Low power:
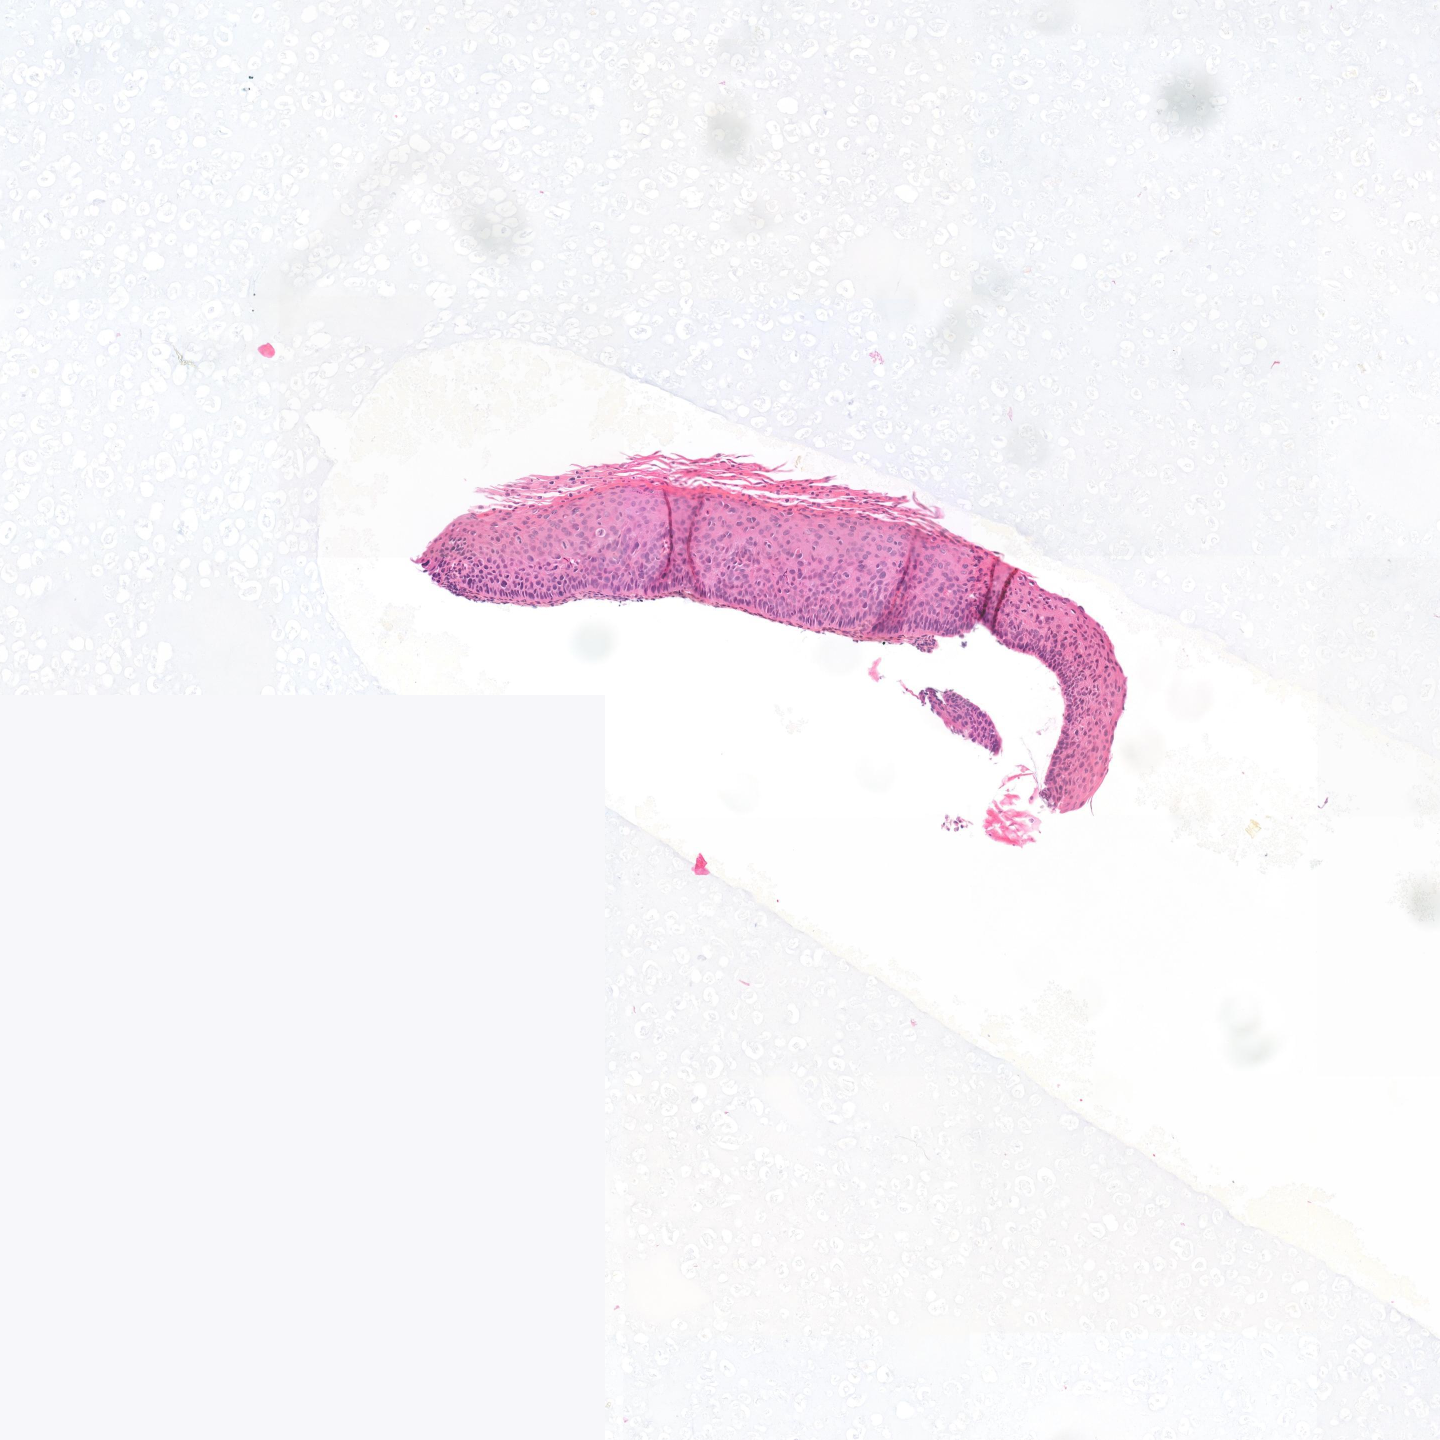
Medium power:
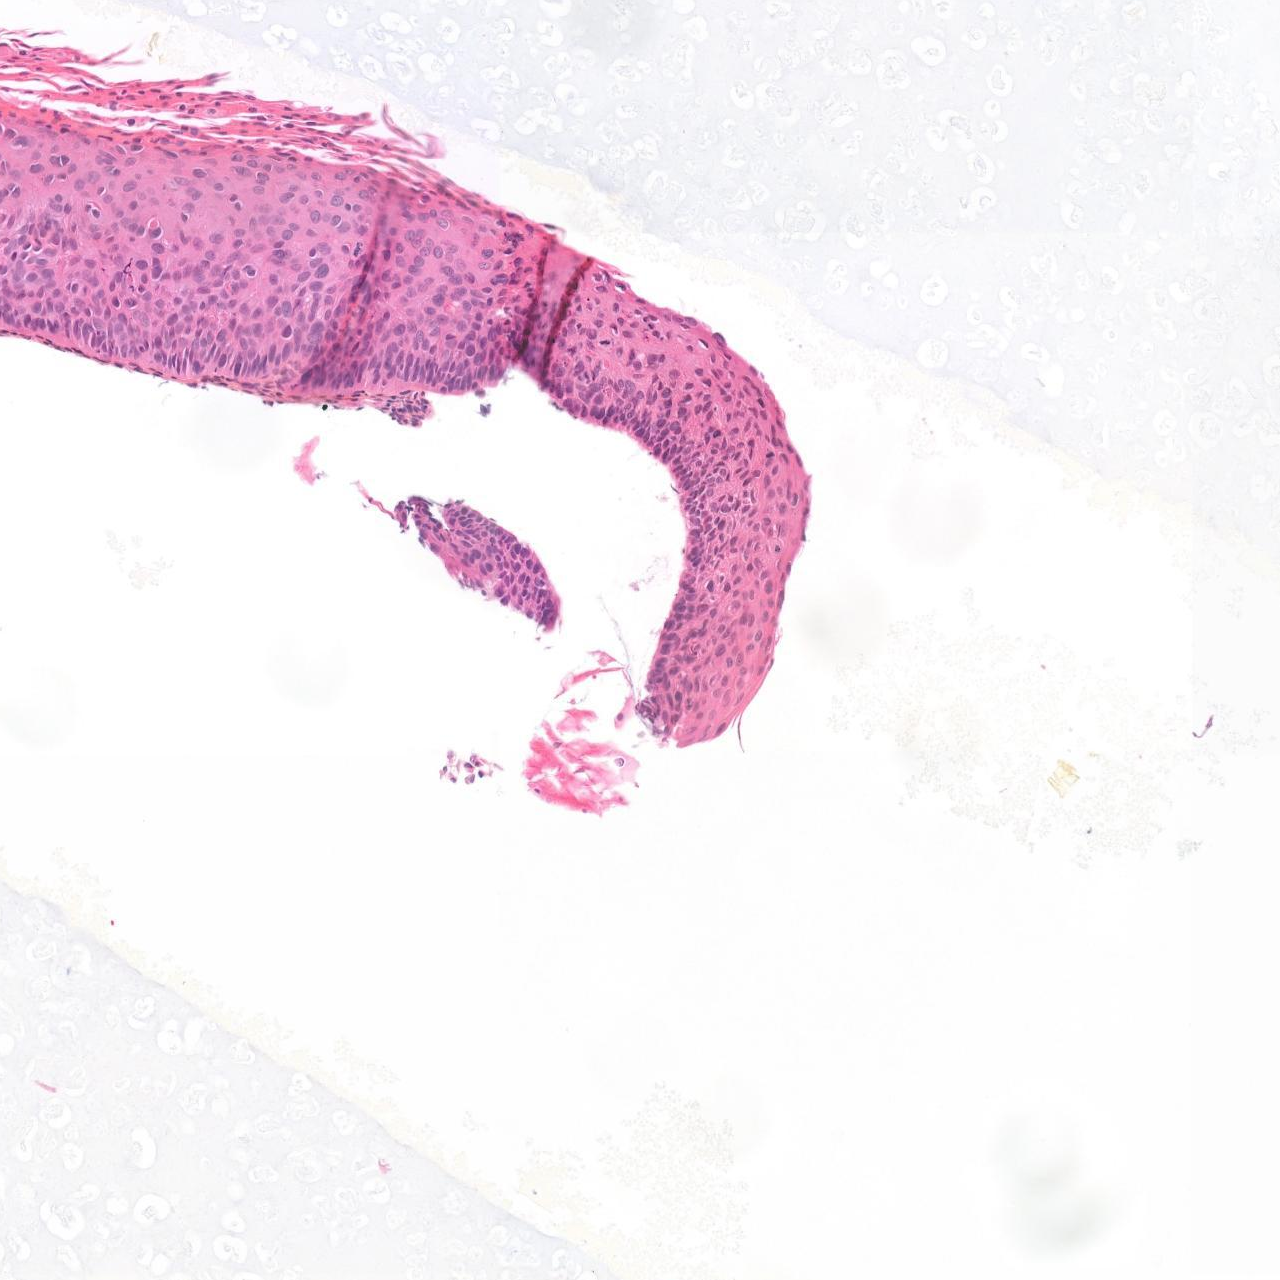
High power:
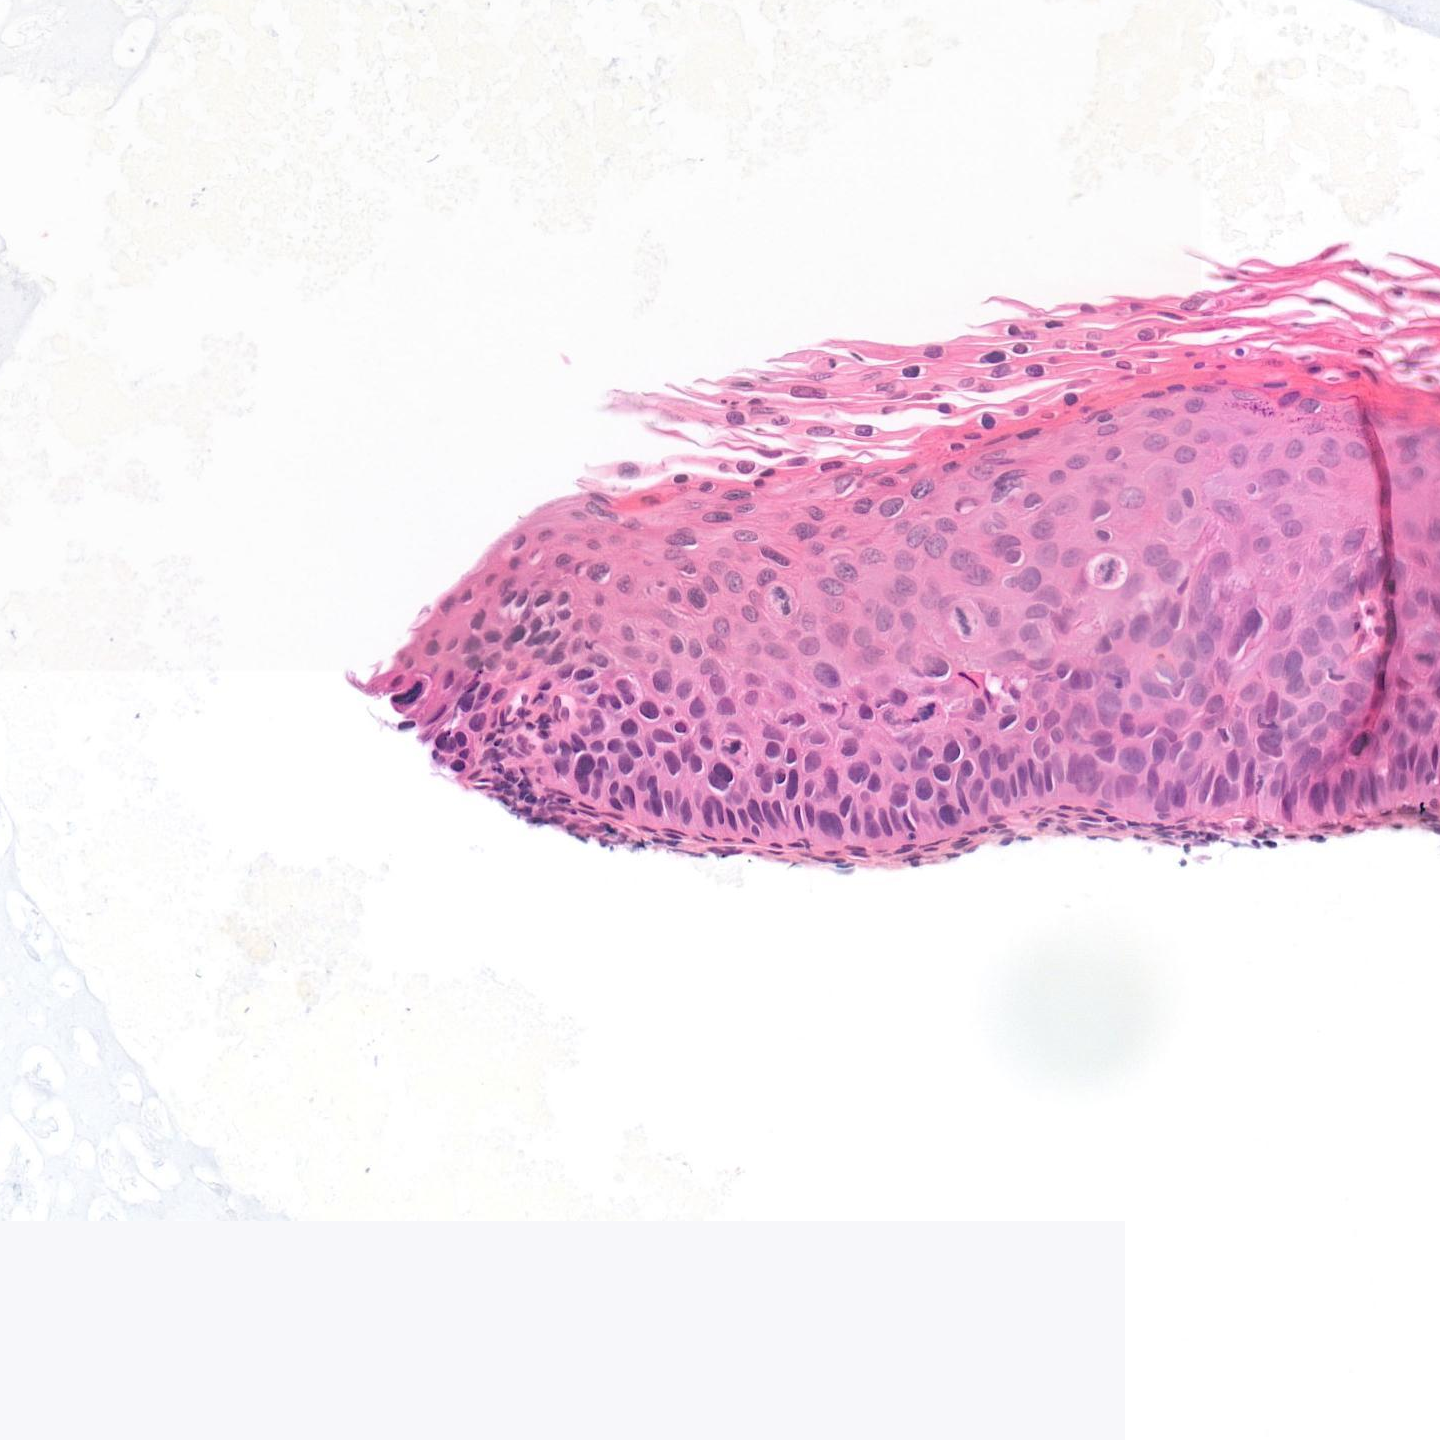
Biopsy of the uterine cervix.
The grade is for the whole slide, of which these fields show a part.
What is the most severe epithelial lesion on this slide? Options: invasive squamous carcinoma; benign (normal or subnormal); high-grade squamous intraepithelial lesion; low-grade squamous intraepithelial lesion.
High-grade squamous intraepithelial lesion.